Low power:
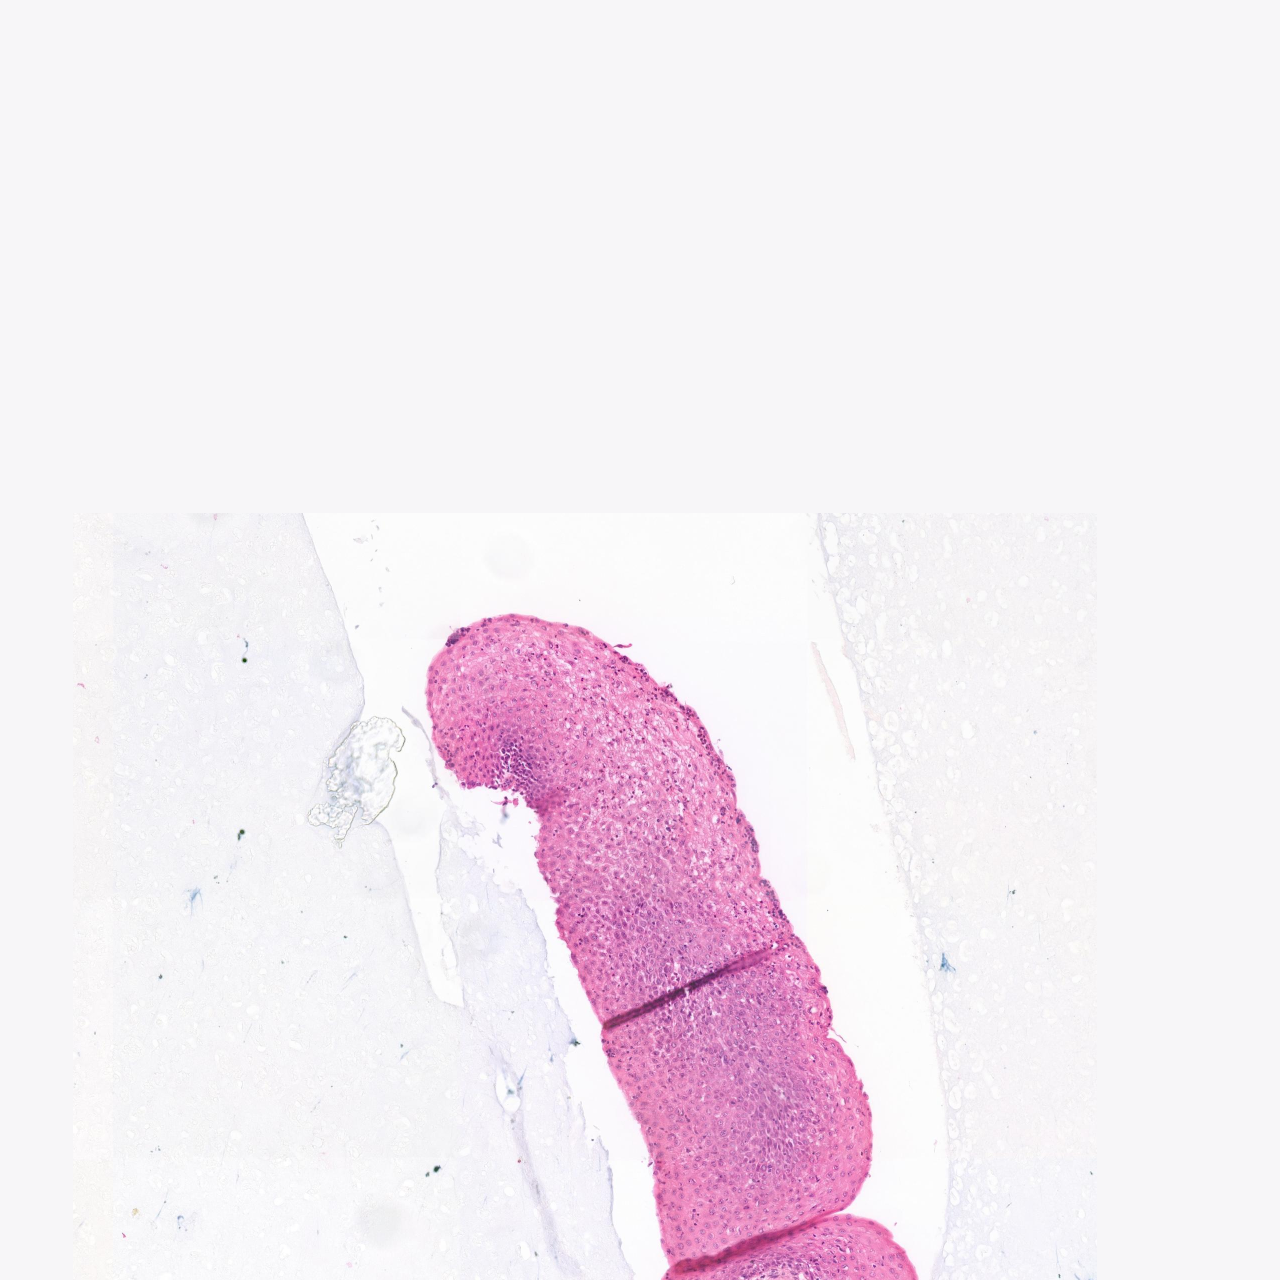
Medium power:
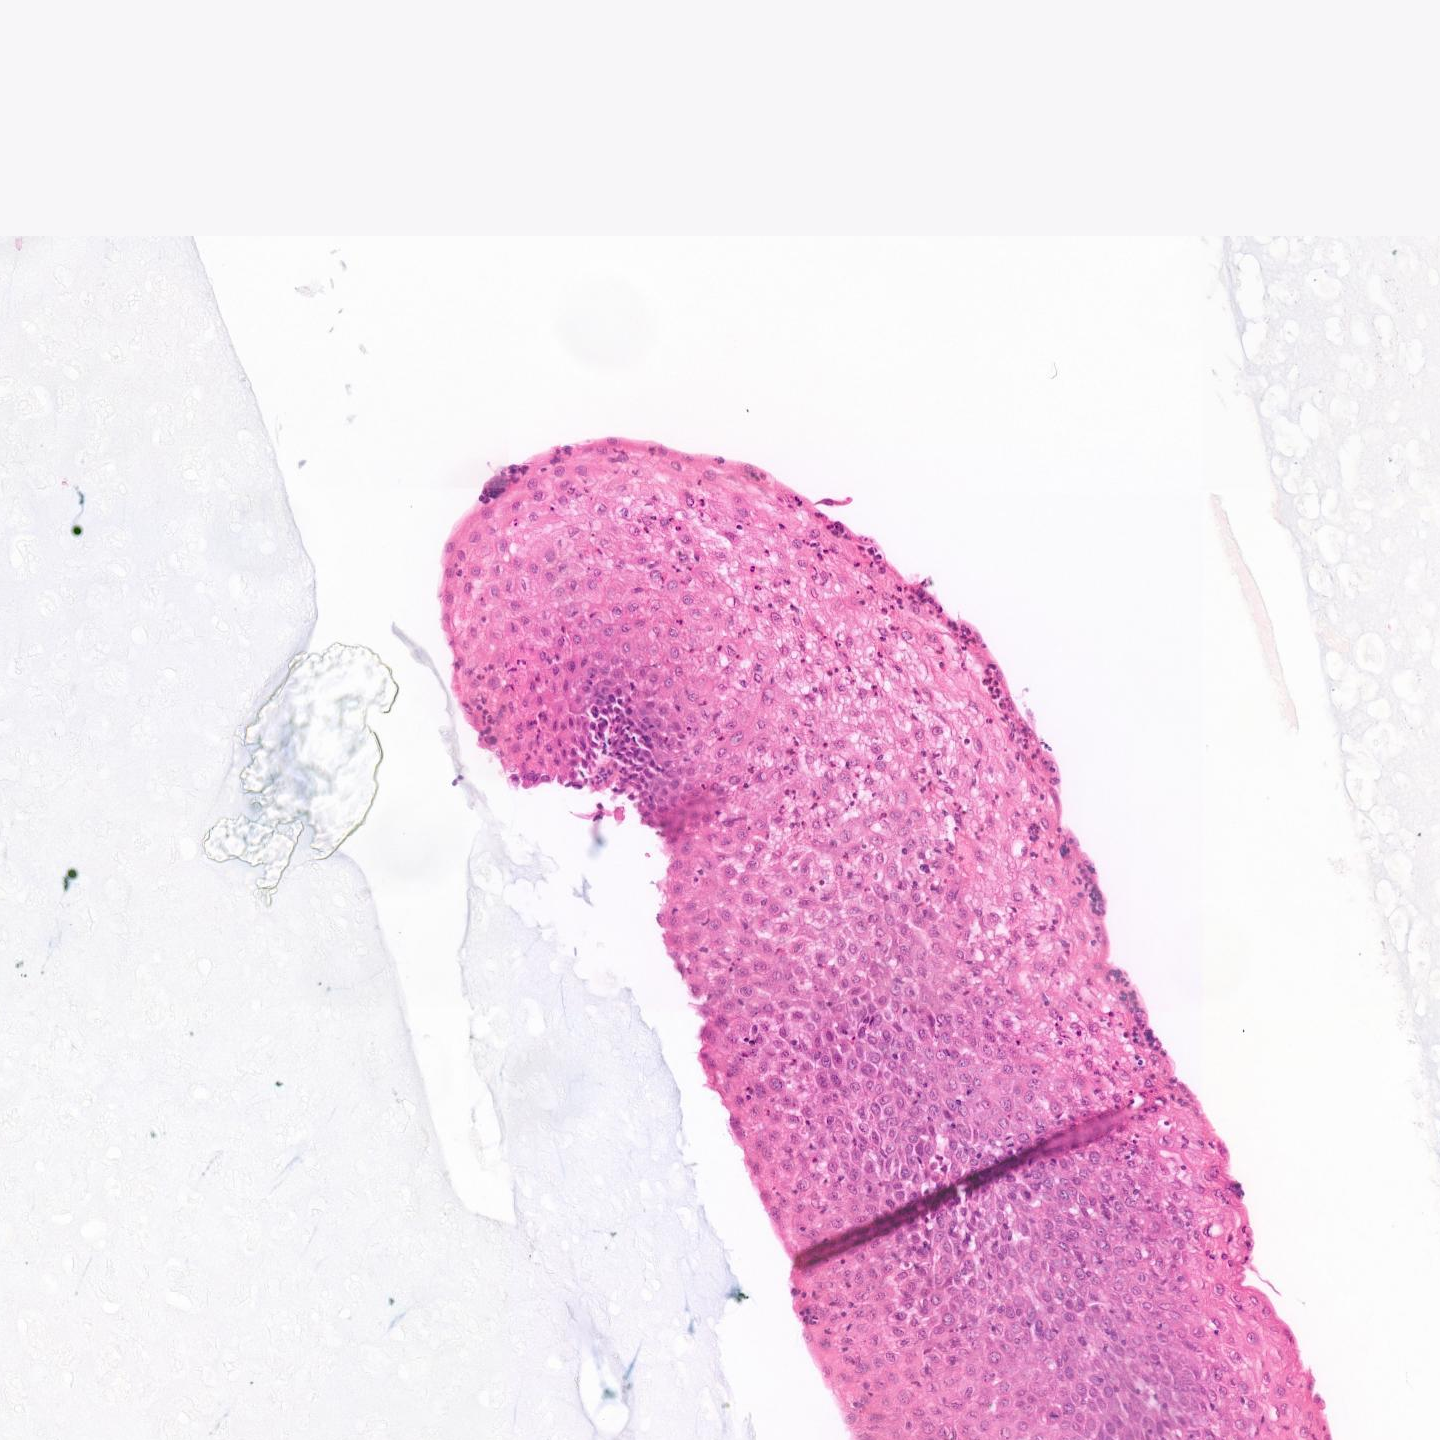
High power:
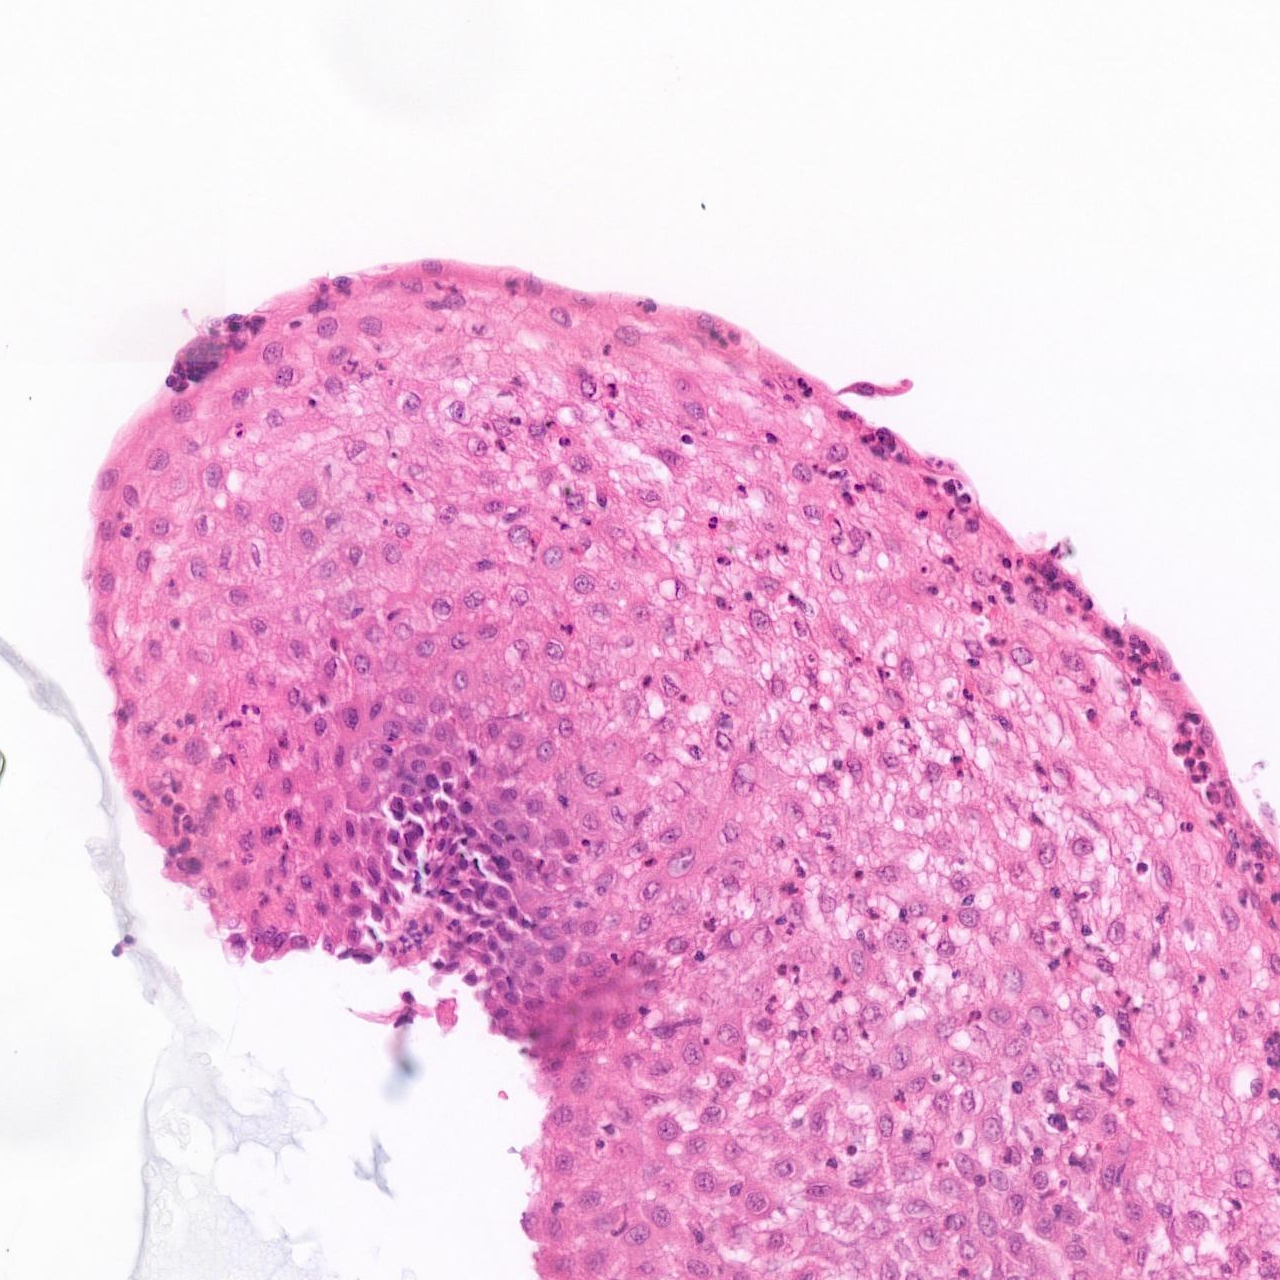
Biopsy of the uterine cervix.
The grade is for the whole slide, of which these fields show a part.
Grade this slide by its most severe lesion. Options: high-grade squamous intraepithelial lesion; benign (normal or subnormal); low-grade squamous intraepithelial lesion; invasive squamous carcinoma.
Benign (normal or subnormal).